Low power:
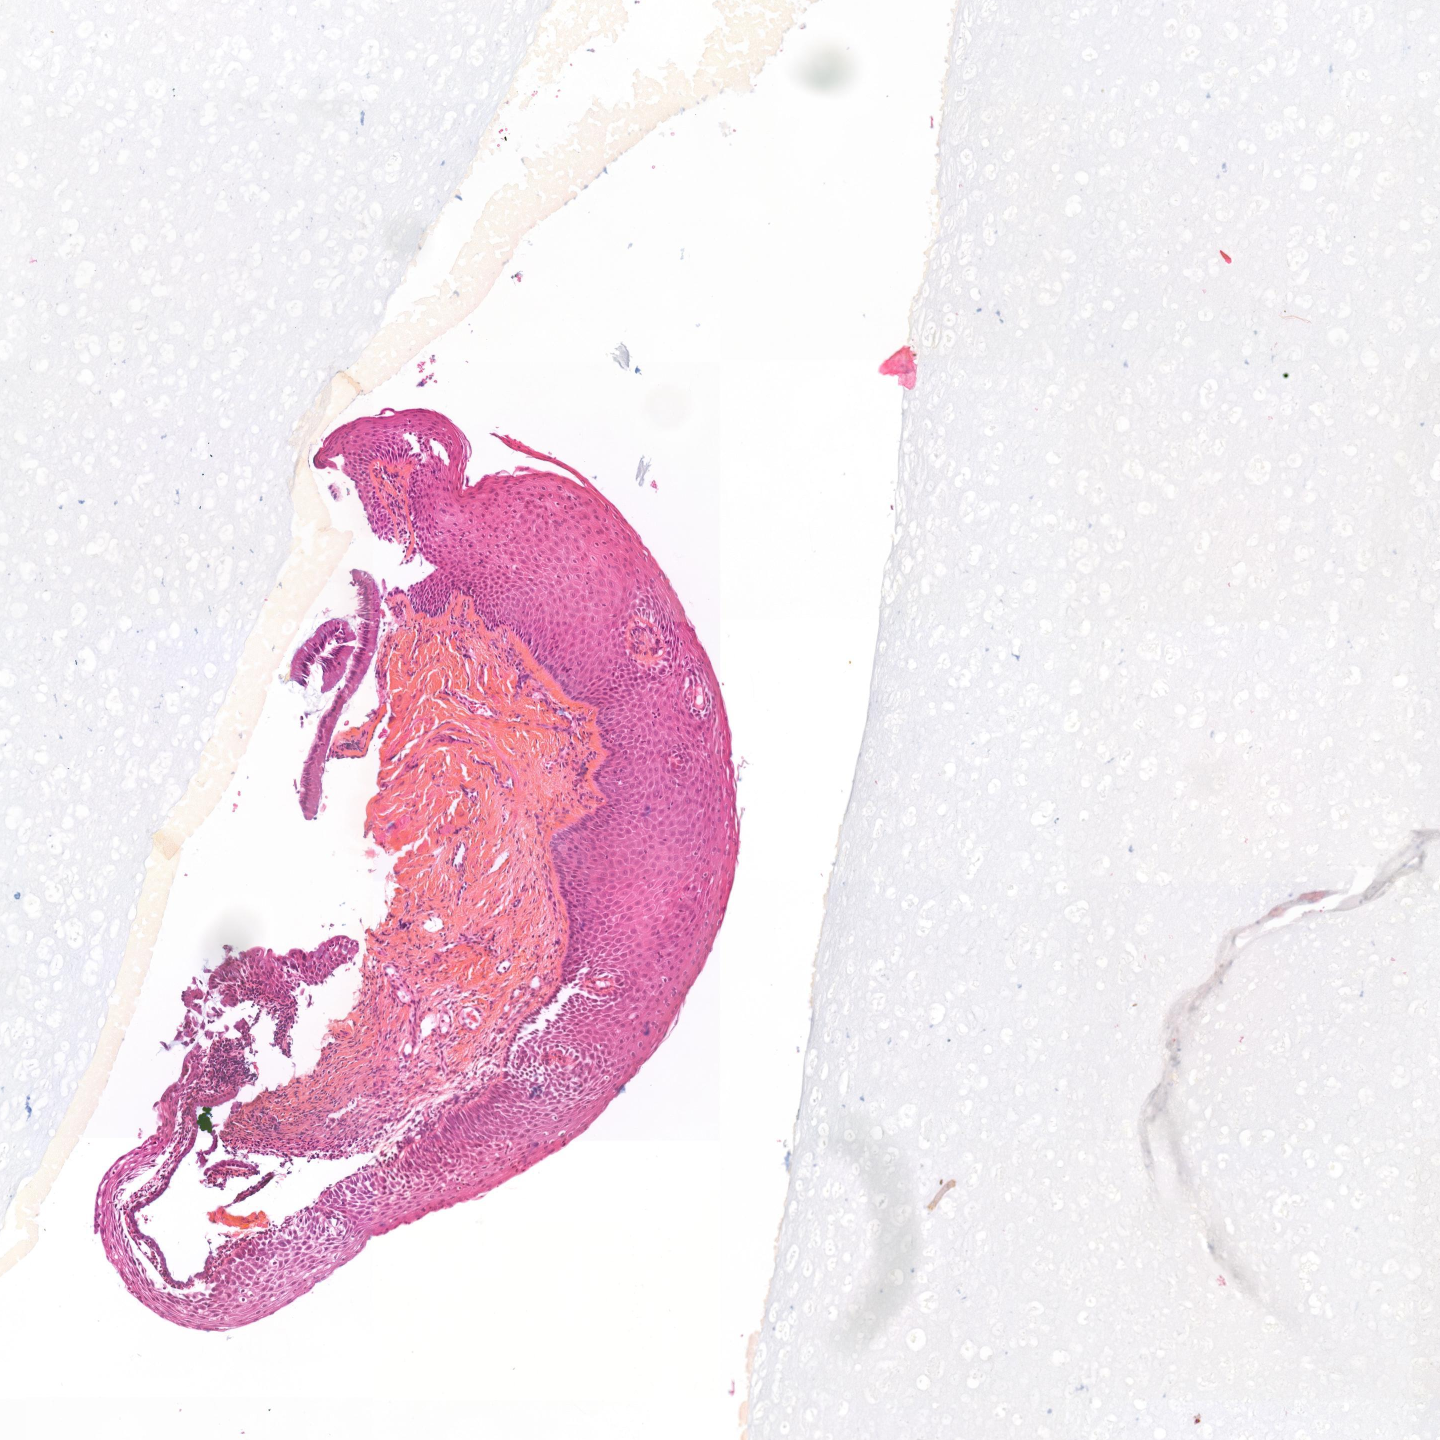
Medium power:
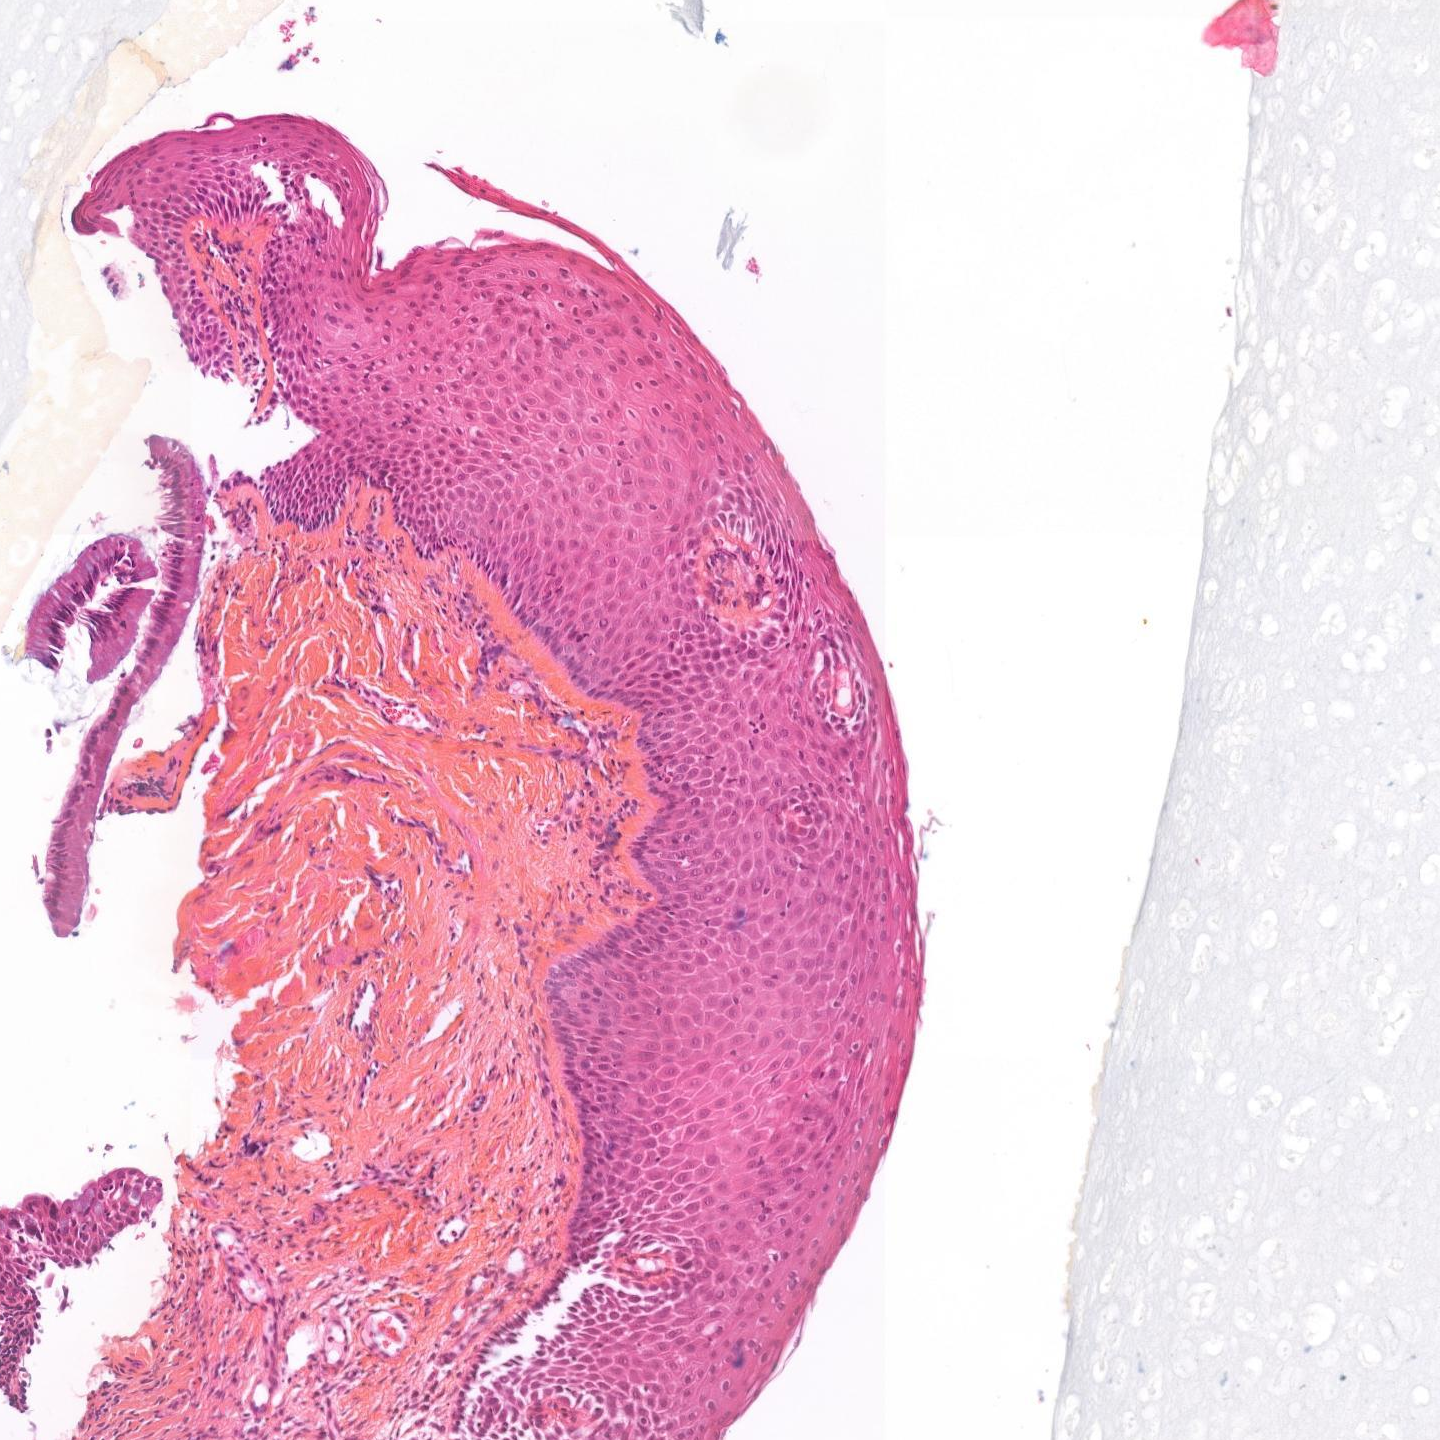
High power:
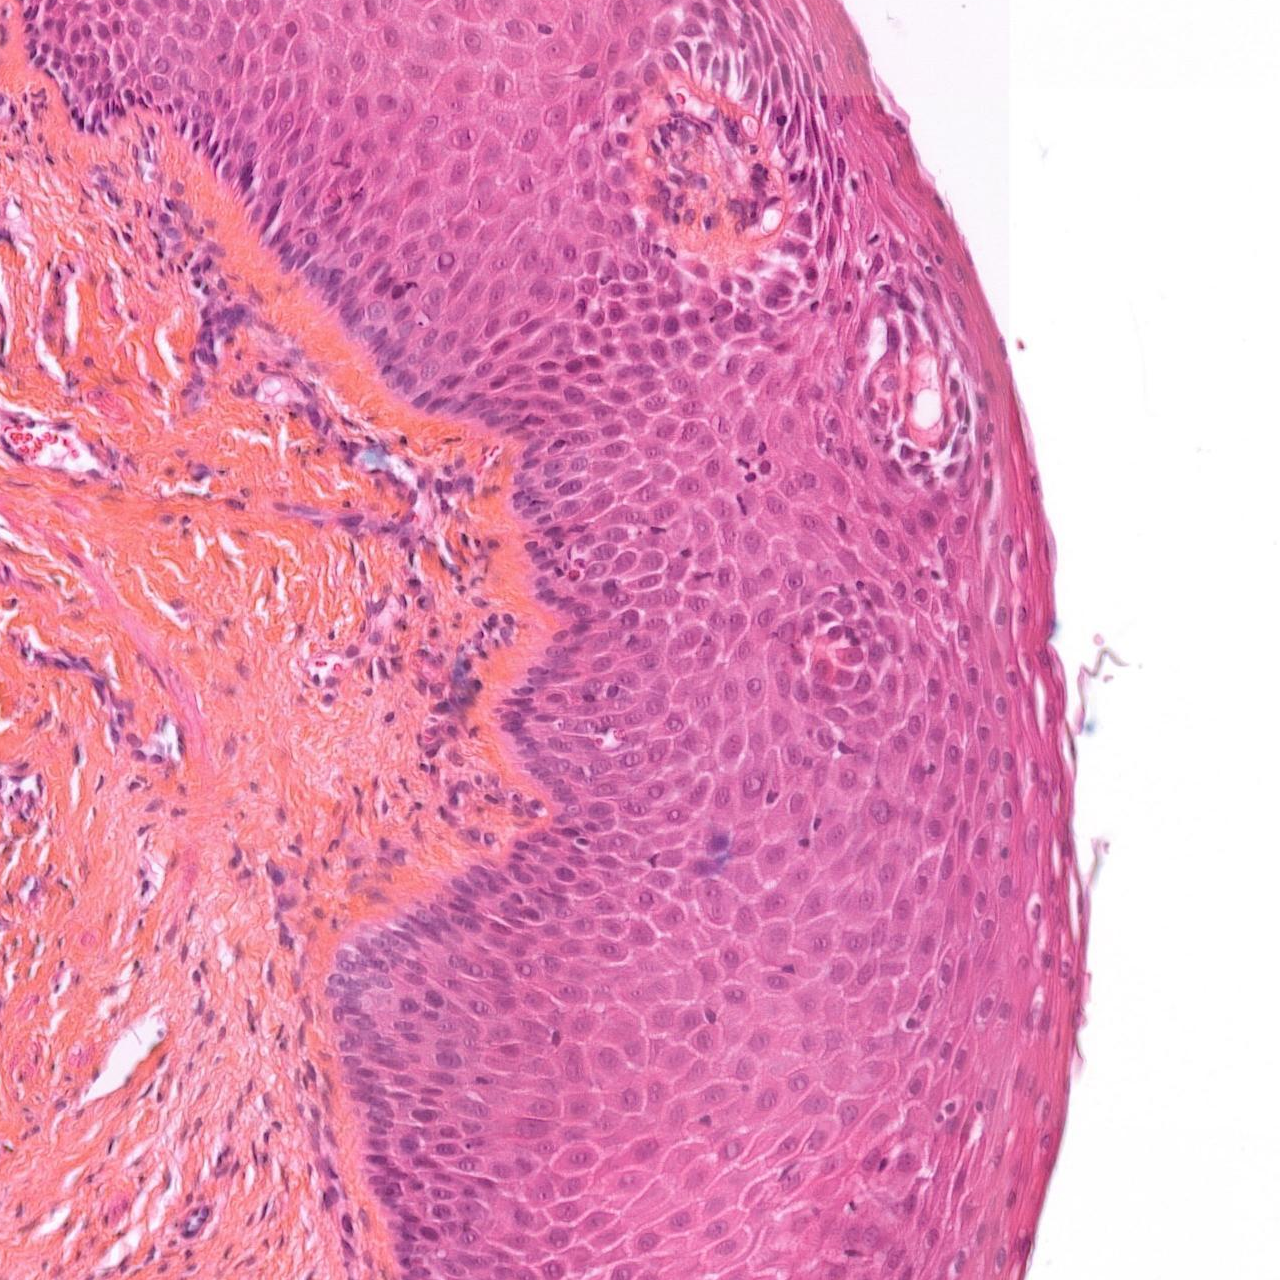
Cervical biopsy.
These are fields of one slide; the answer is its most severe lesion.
Benign.